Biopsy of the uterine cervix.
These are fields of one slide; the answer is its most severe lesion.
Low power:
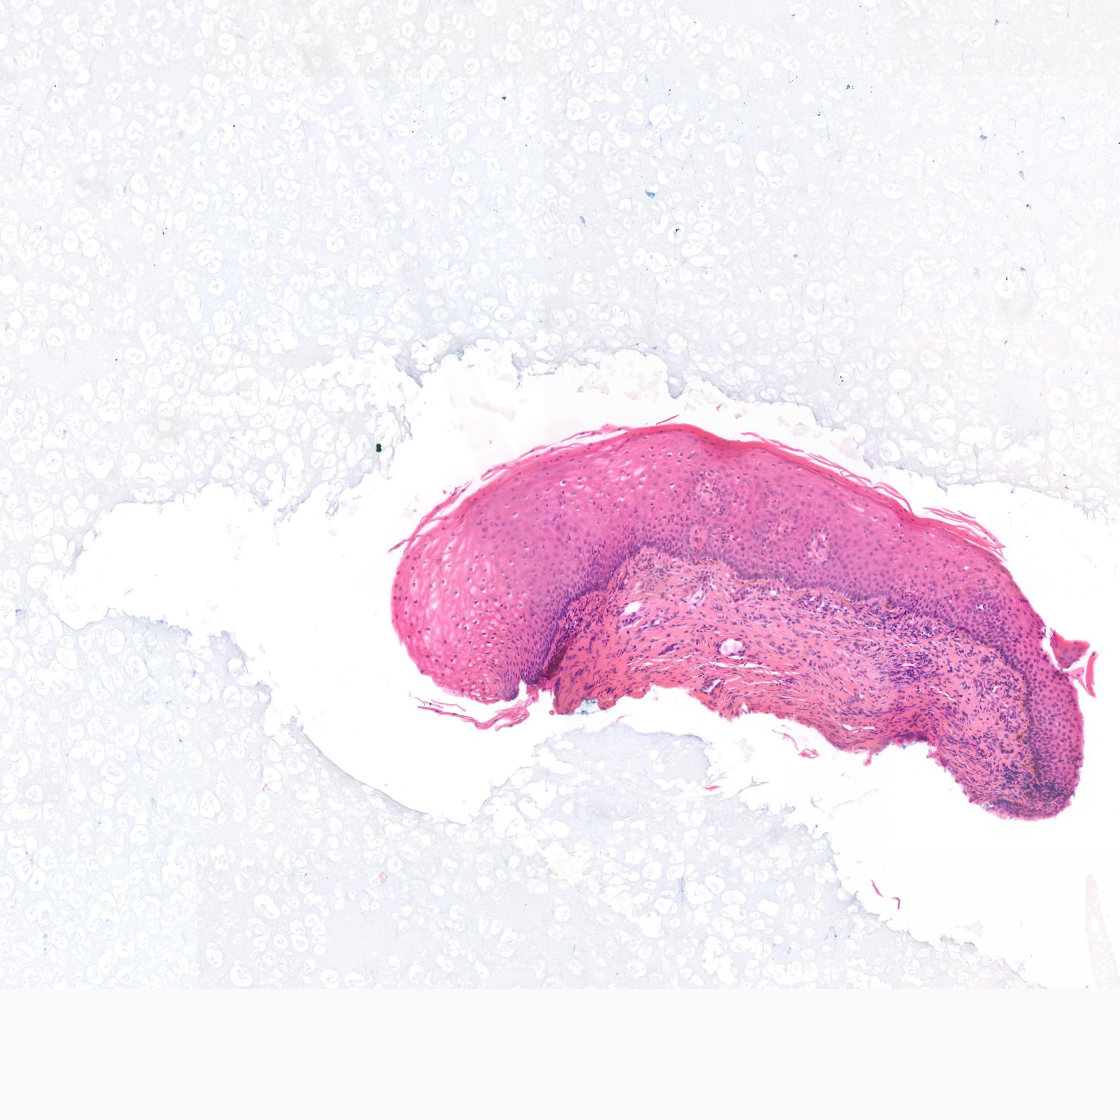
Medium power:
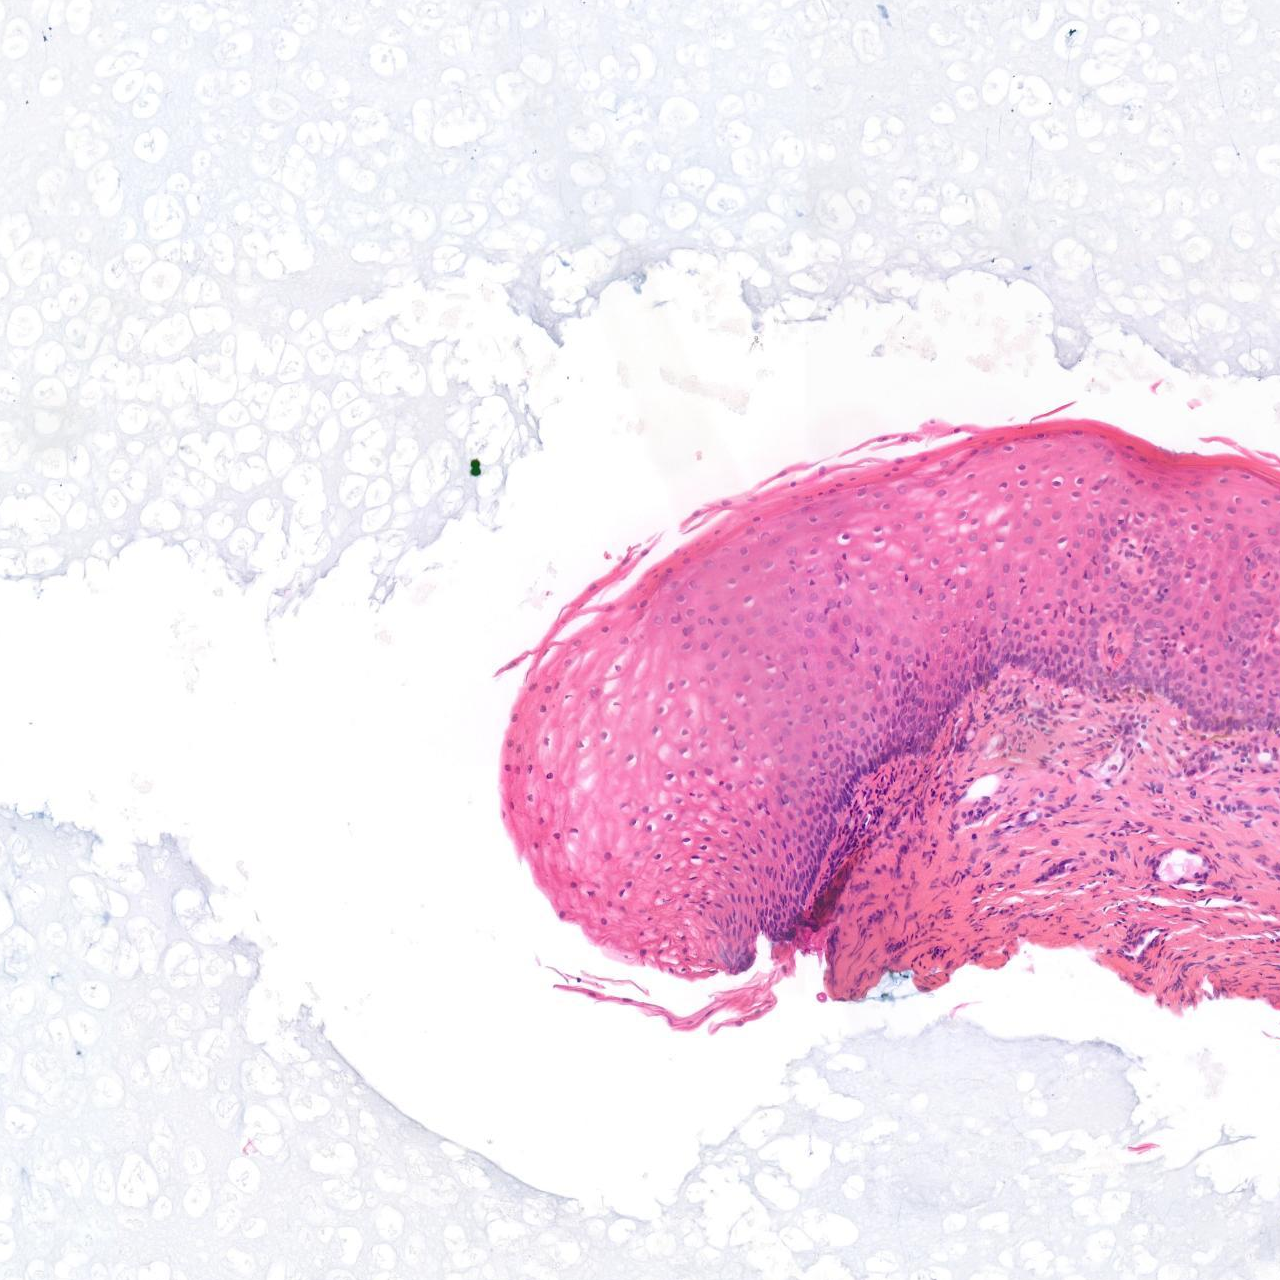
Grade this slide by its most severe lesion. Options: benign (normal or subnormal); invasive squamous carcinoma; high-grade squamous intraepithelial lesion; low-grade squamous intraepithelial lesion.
Benign (normal or subnormal).